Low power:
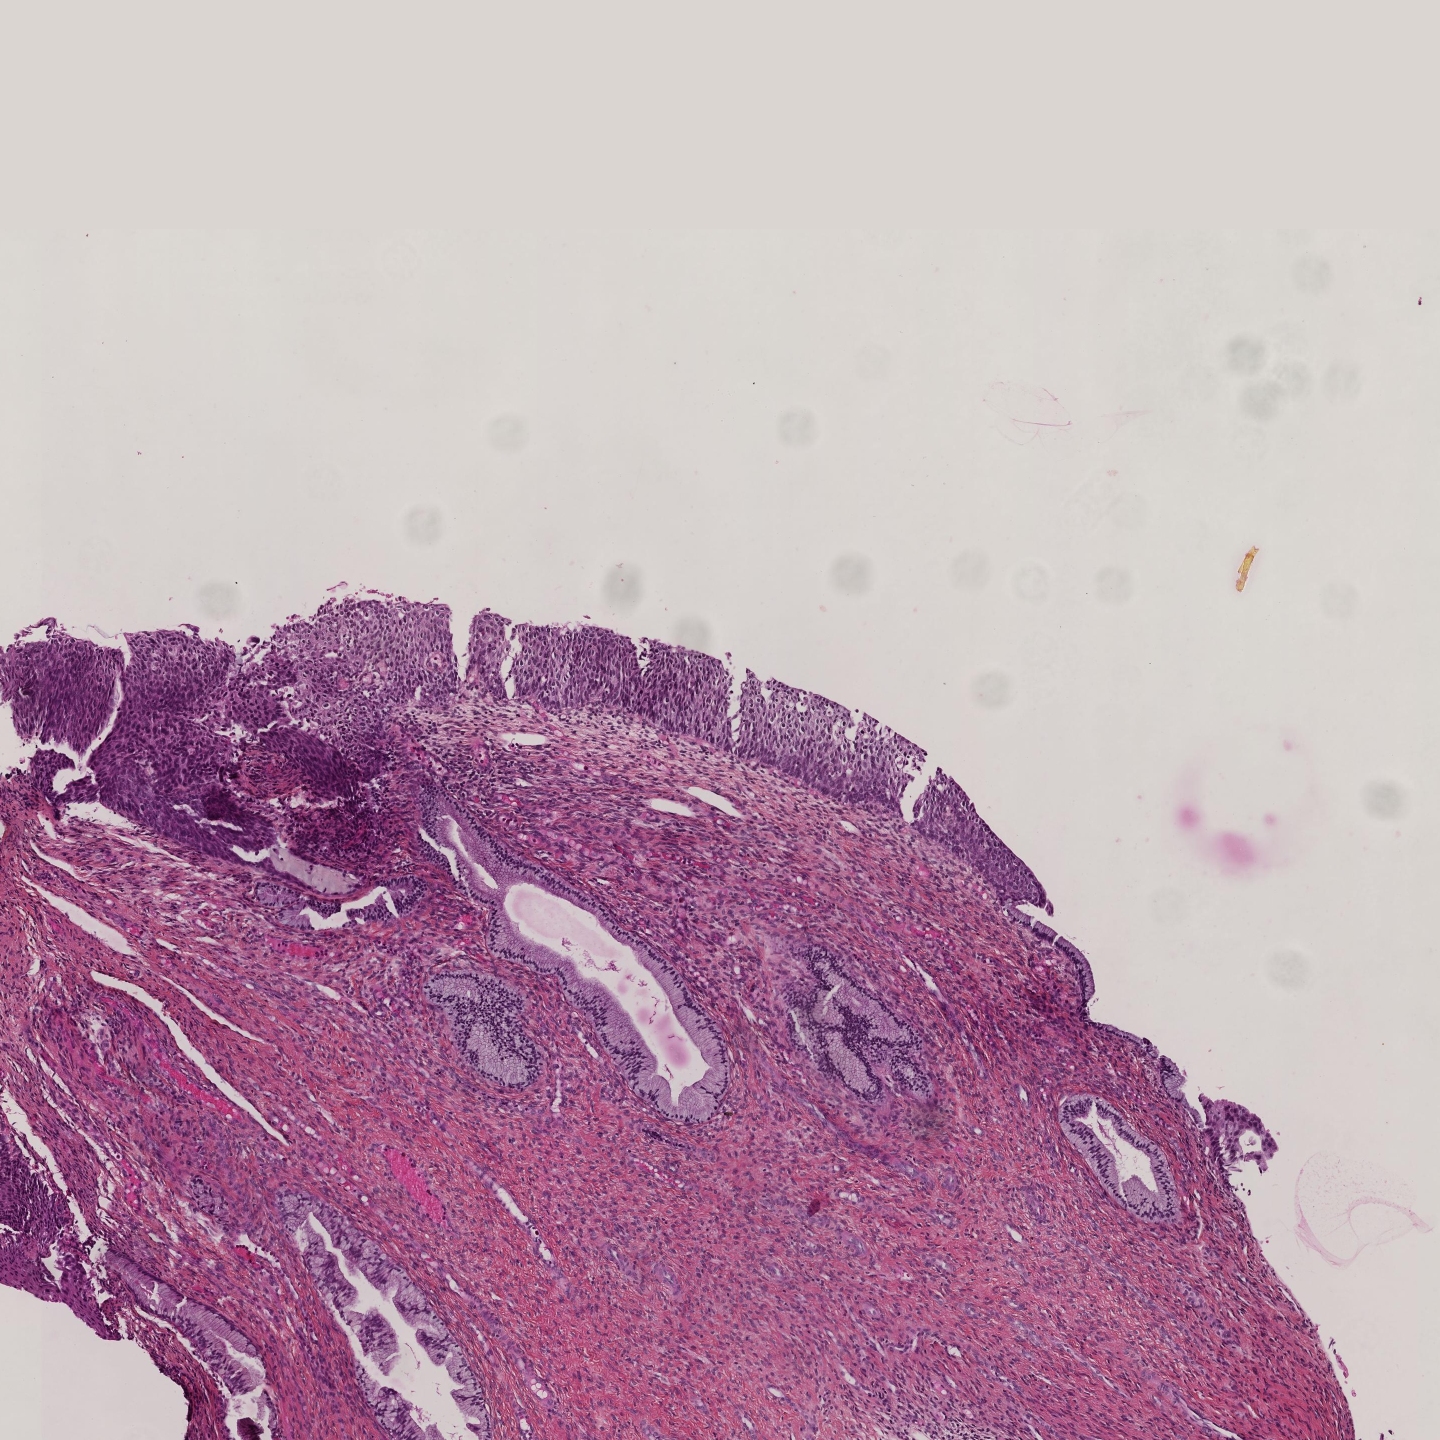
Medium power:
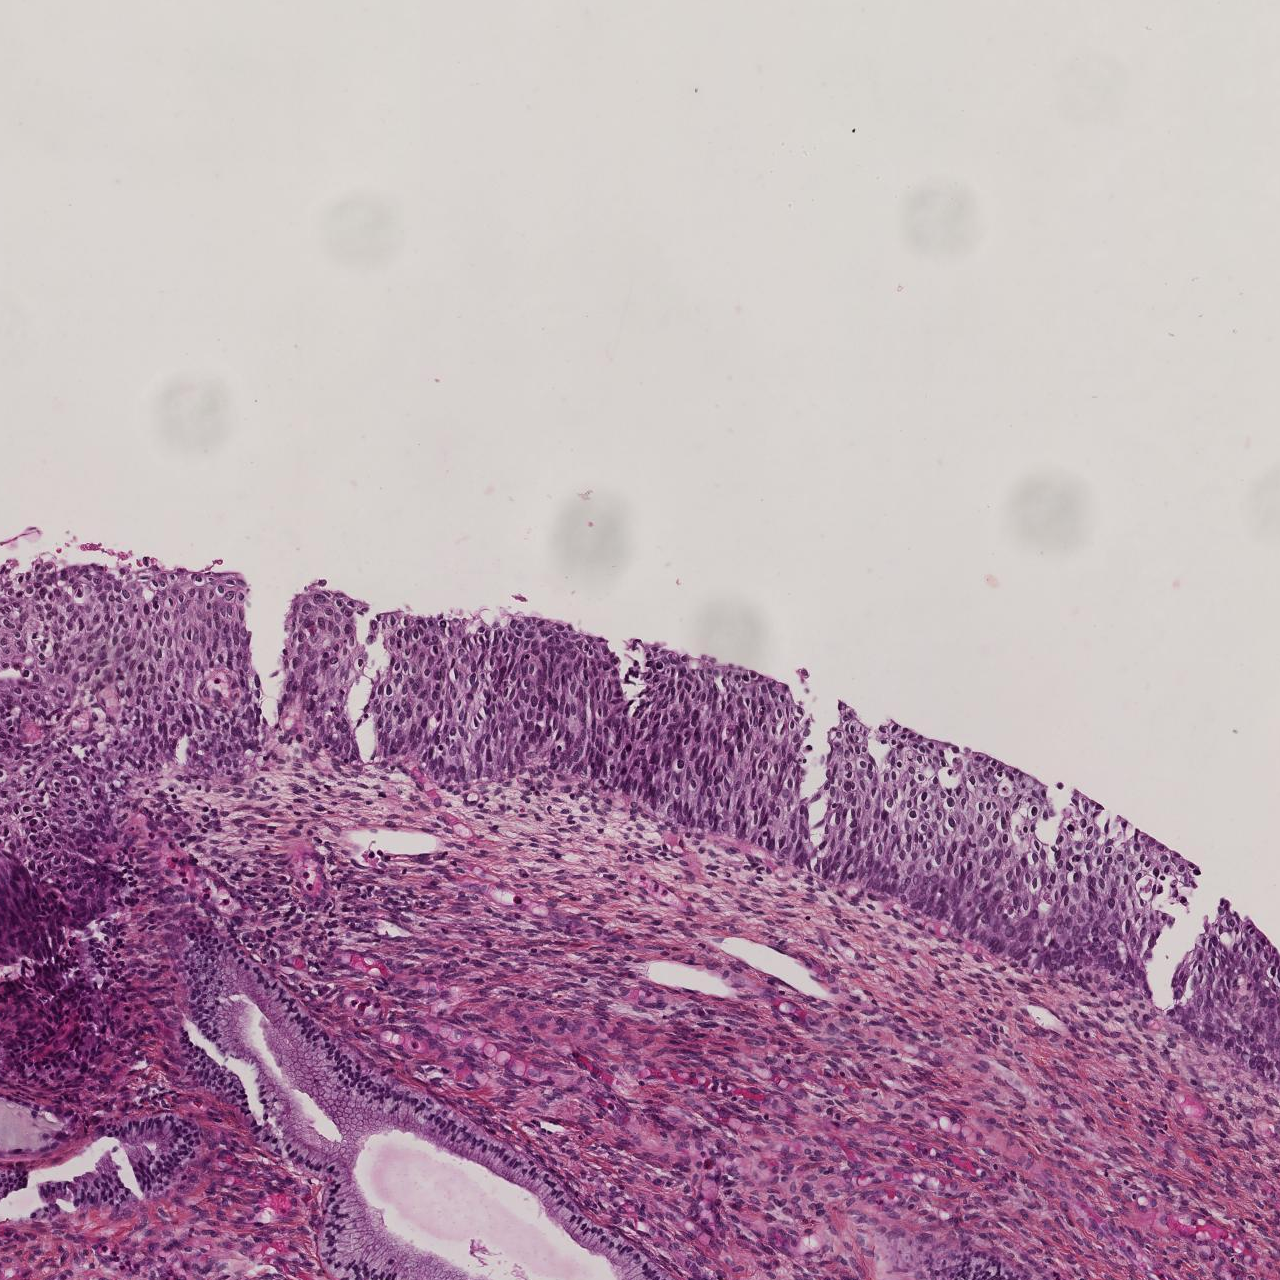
Cervical biopsy.
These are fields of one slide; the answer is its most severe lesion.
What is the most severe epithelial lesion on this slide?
Most severe finding on the slide: HSIL (high-grade squamous intraepithelial lesion).